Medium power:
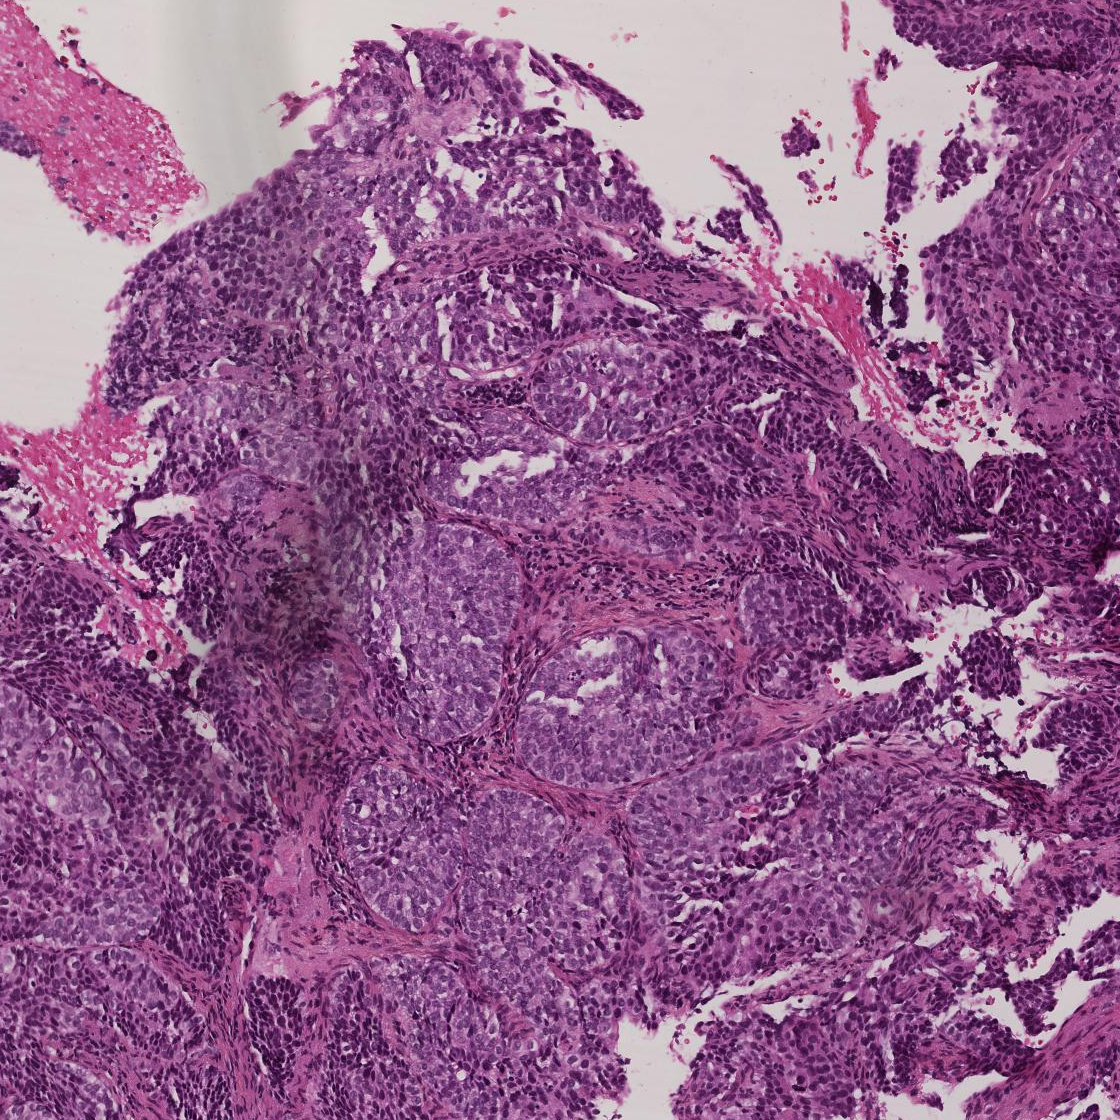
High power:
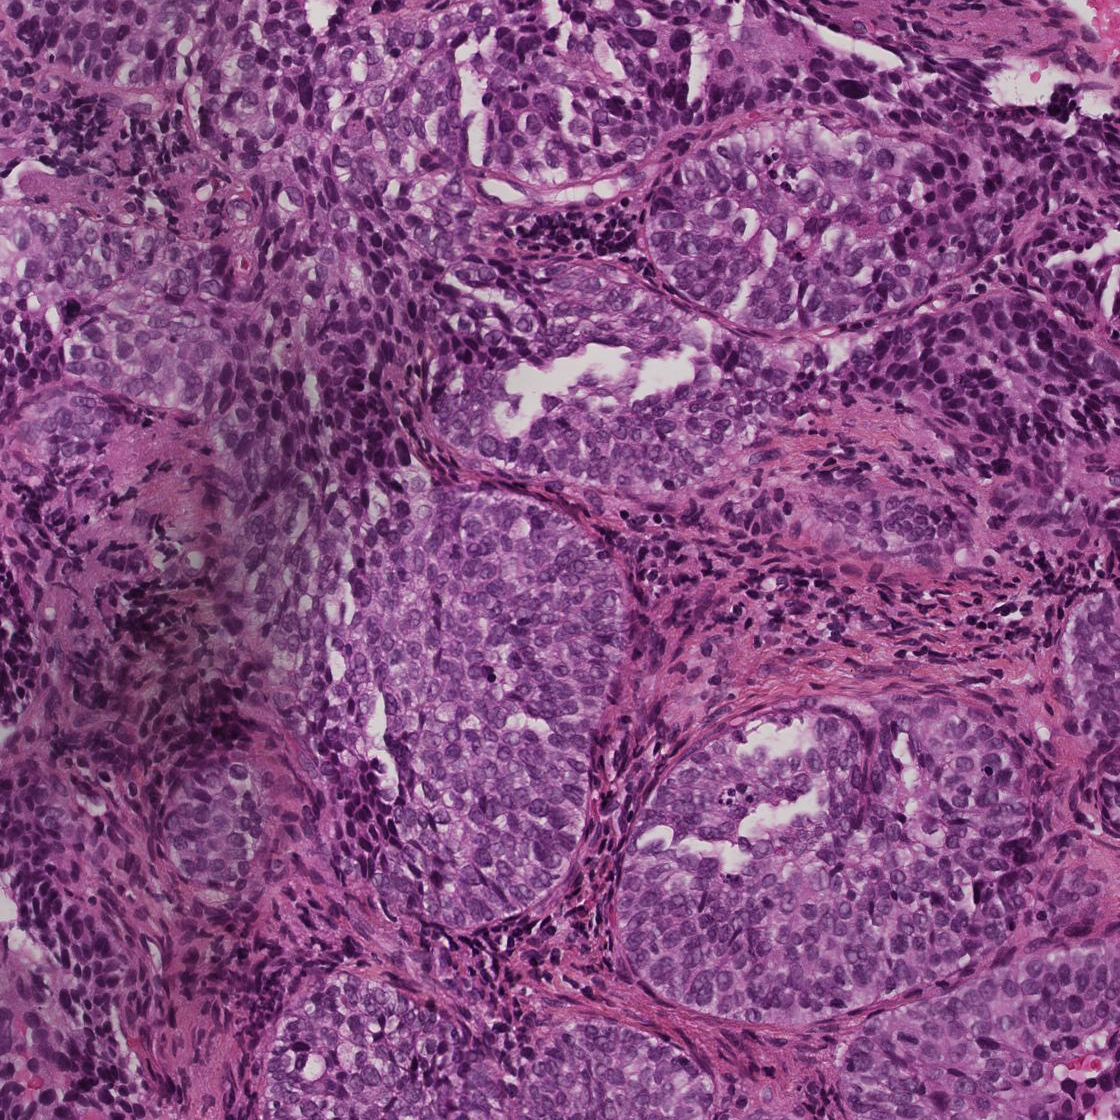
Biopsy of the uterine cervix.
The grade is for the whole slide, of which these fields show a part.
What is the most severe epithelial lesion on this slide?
Most severe finding on the slide: invasive cancer (squamous carcinoma).